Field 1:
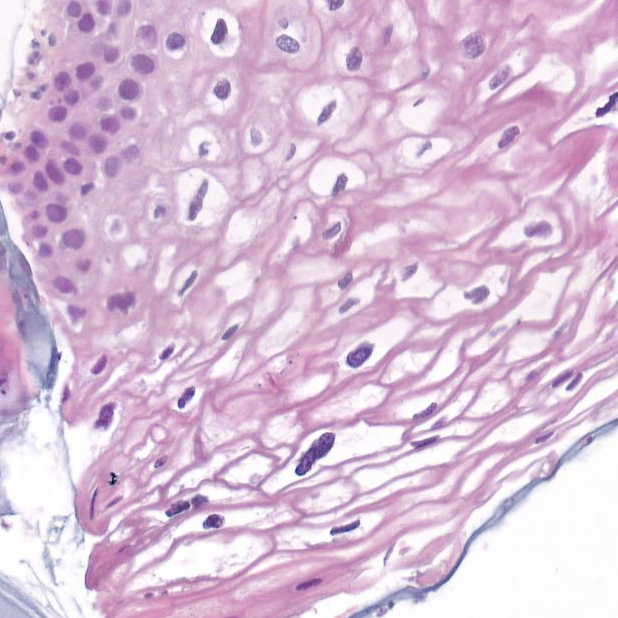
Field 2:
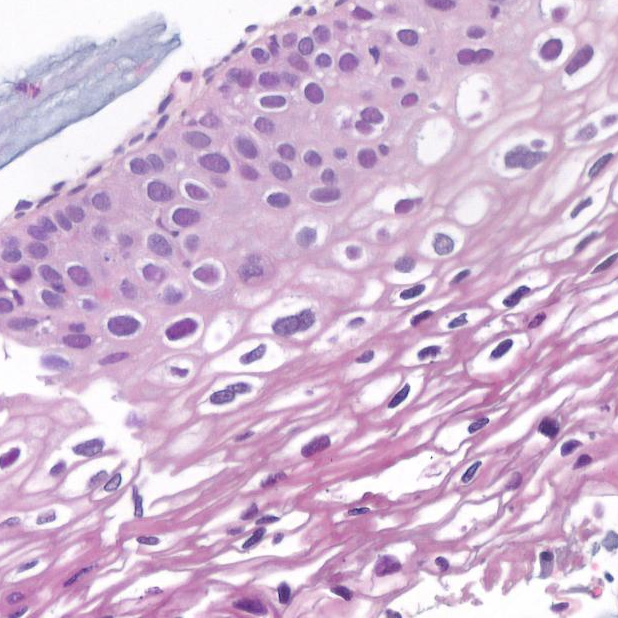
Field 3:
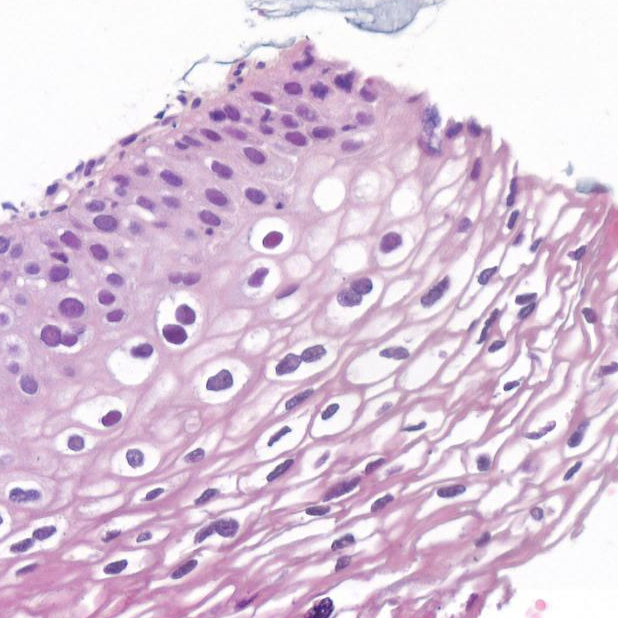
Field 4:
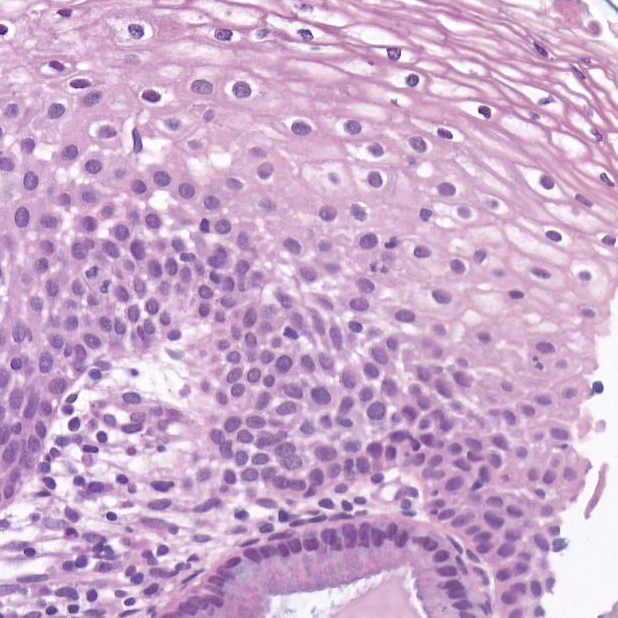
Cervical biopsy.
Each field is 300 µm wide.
Field 1: low-grade squamous intraepithelial lesion.
Field 2: low-grade squamous intraepithelial lesion.
Field 3: low-grade squamous intraepithelial lesion.
Field 4: benign (normal or subnormal).